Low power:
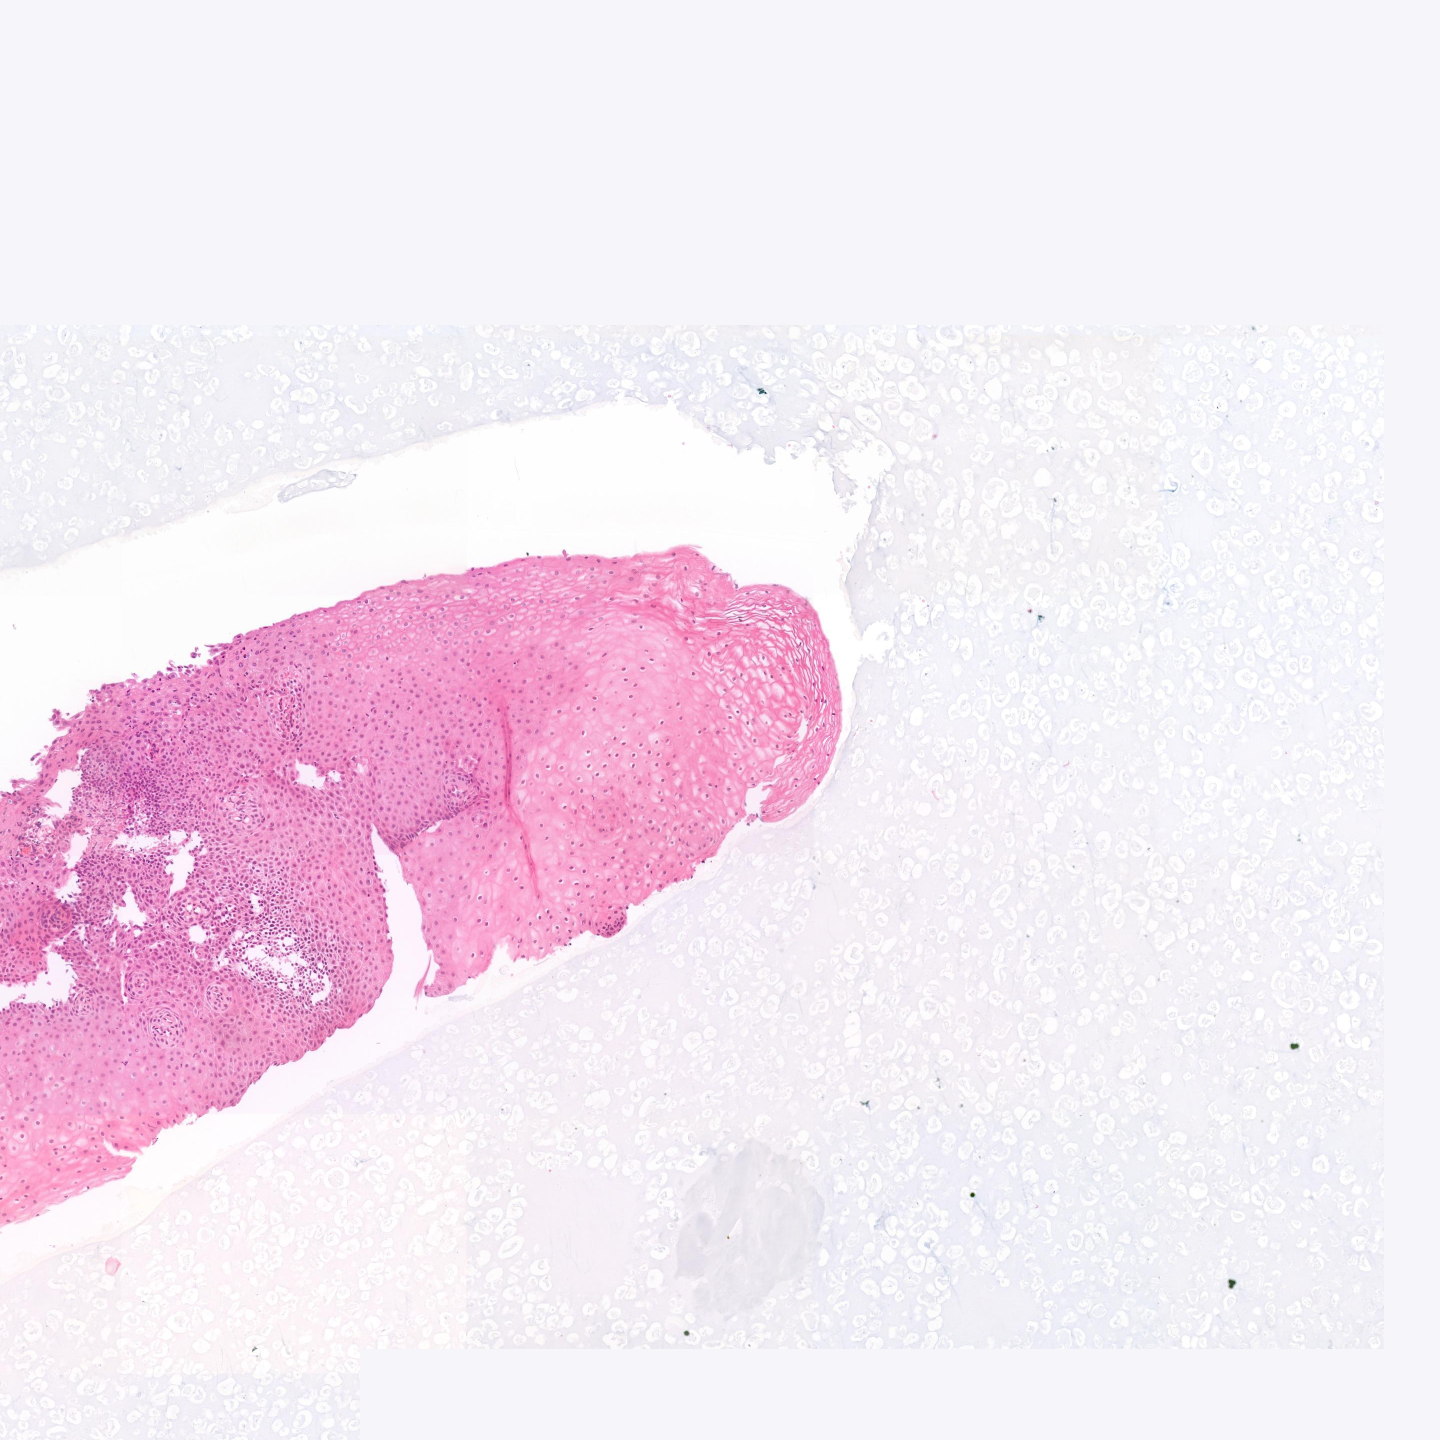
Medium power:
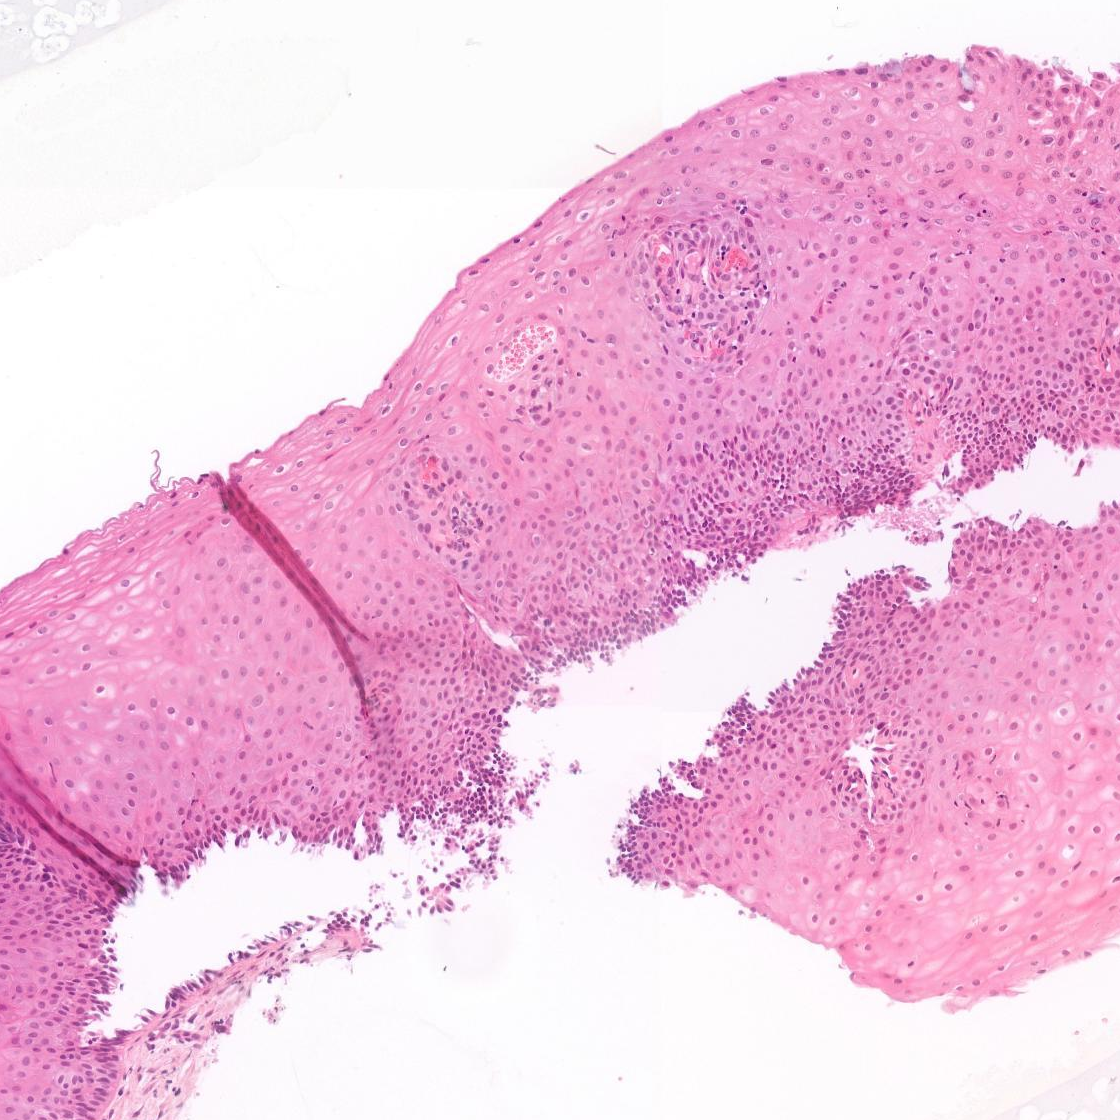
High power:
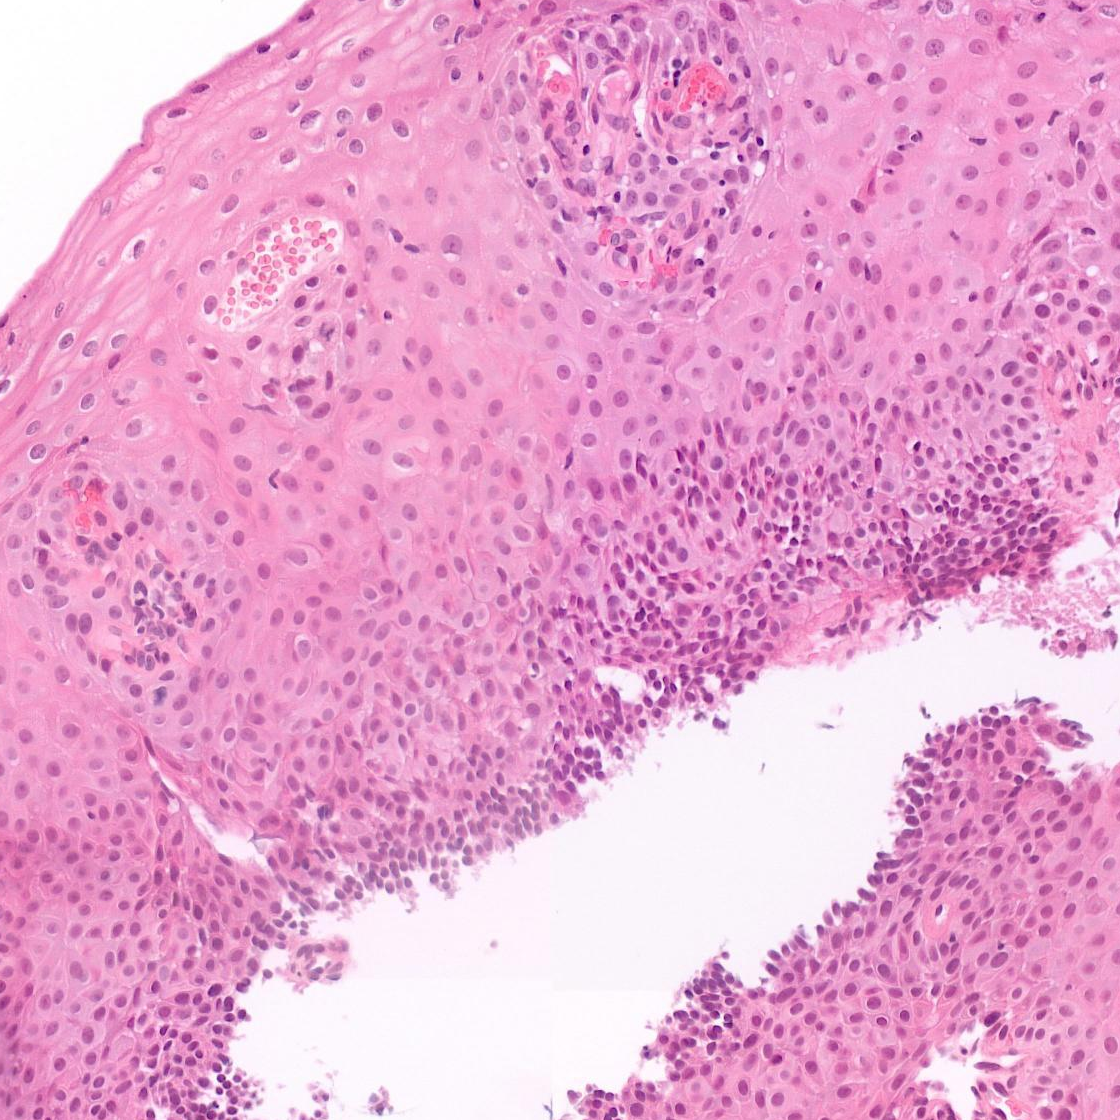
Biopsy of the uterine cervix.
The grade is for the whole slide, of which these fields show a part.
Most severe finding on the slide: benign.